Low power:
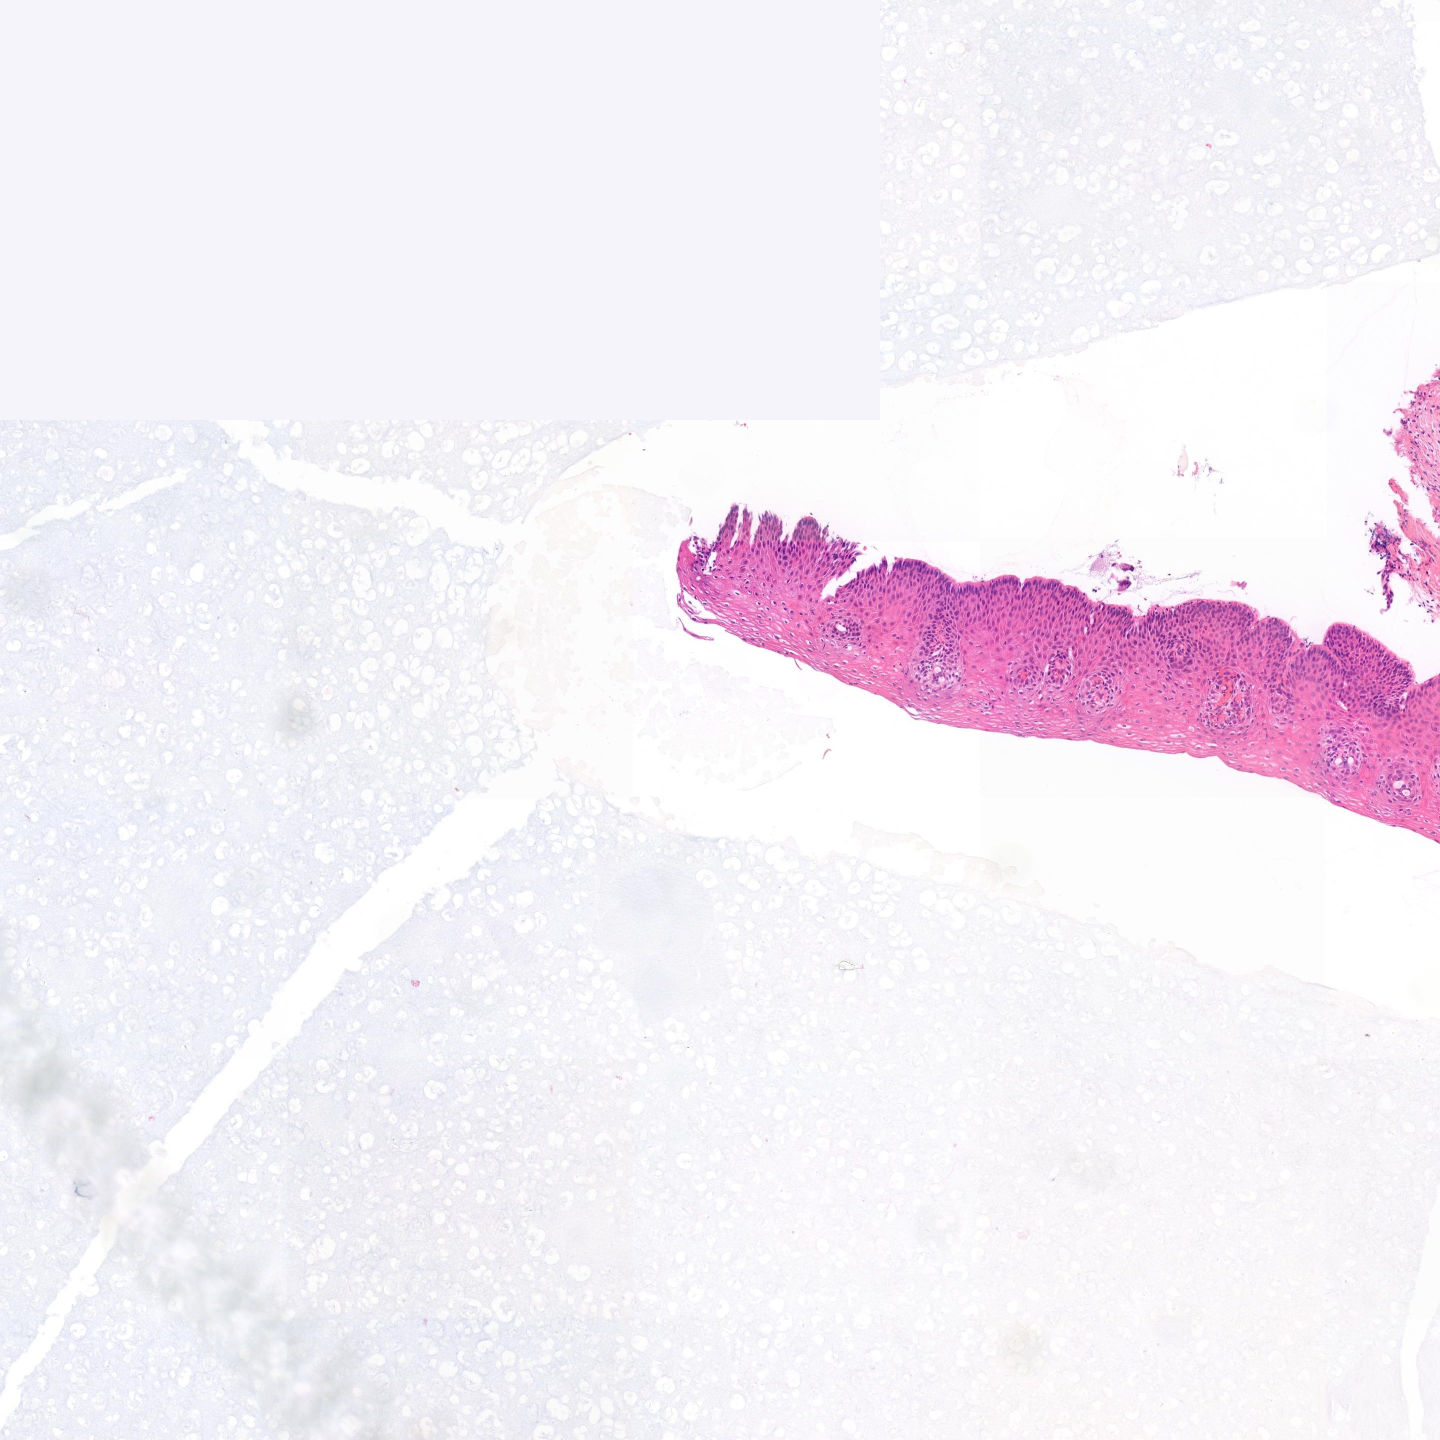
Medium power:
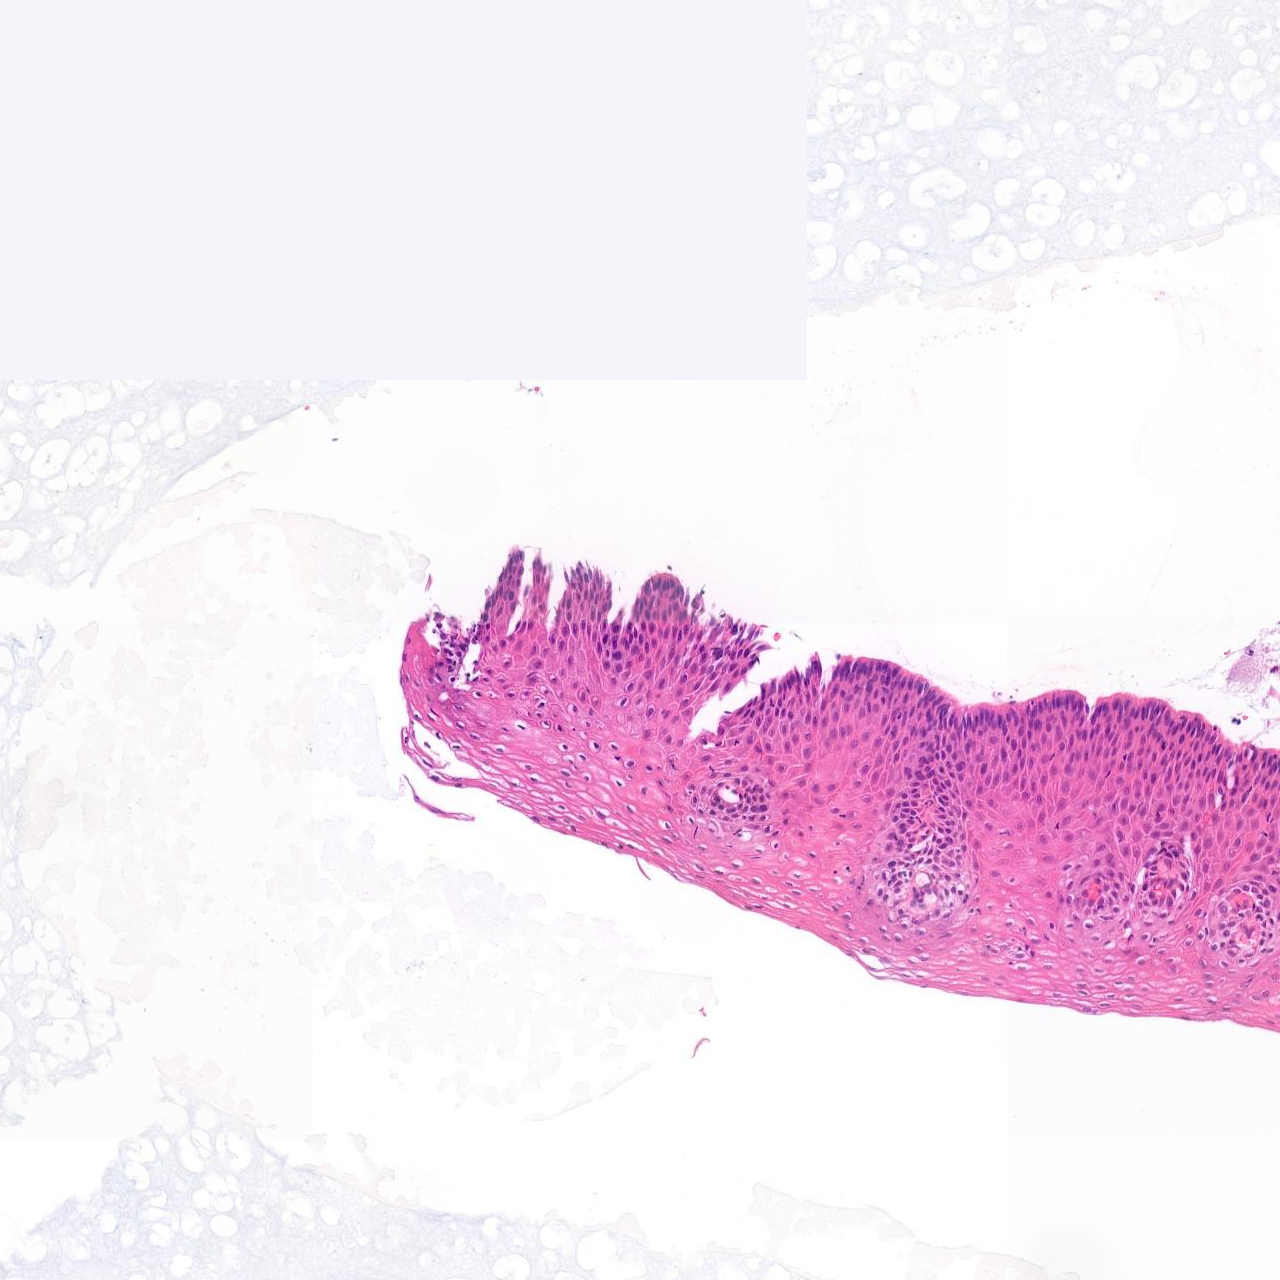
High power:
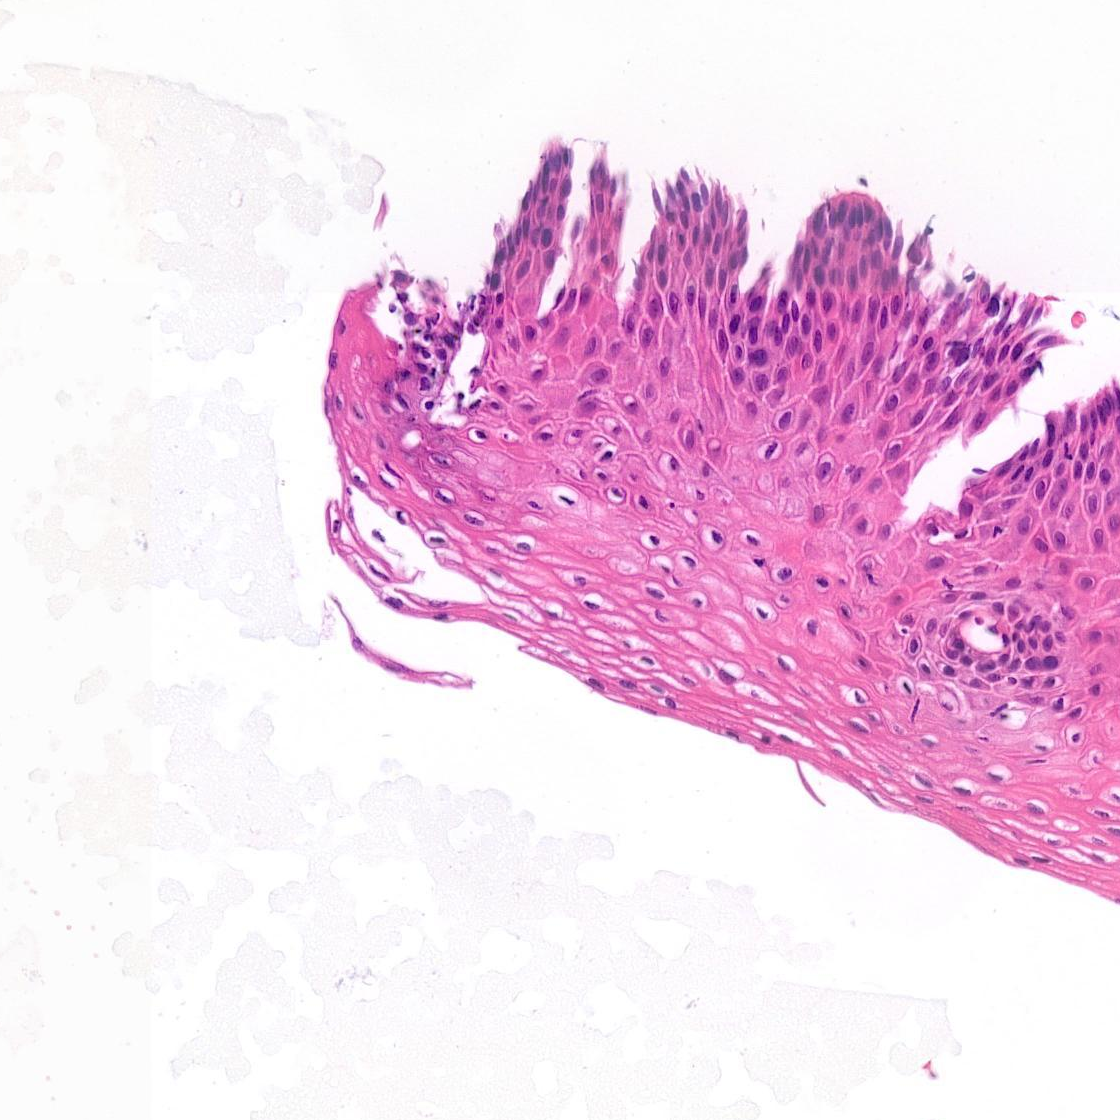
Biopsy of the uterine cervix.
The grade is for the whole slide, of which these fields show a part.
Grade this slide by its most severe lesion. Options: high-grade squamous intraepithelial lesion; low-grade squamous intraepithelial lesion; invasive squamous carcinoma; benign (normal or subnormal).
Low-grade squamous intraepithelial lesion.